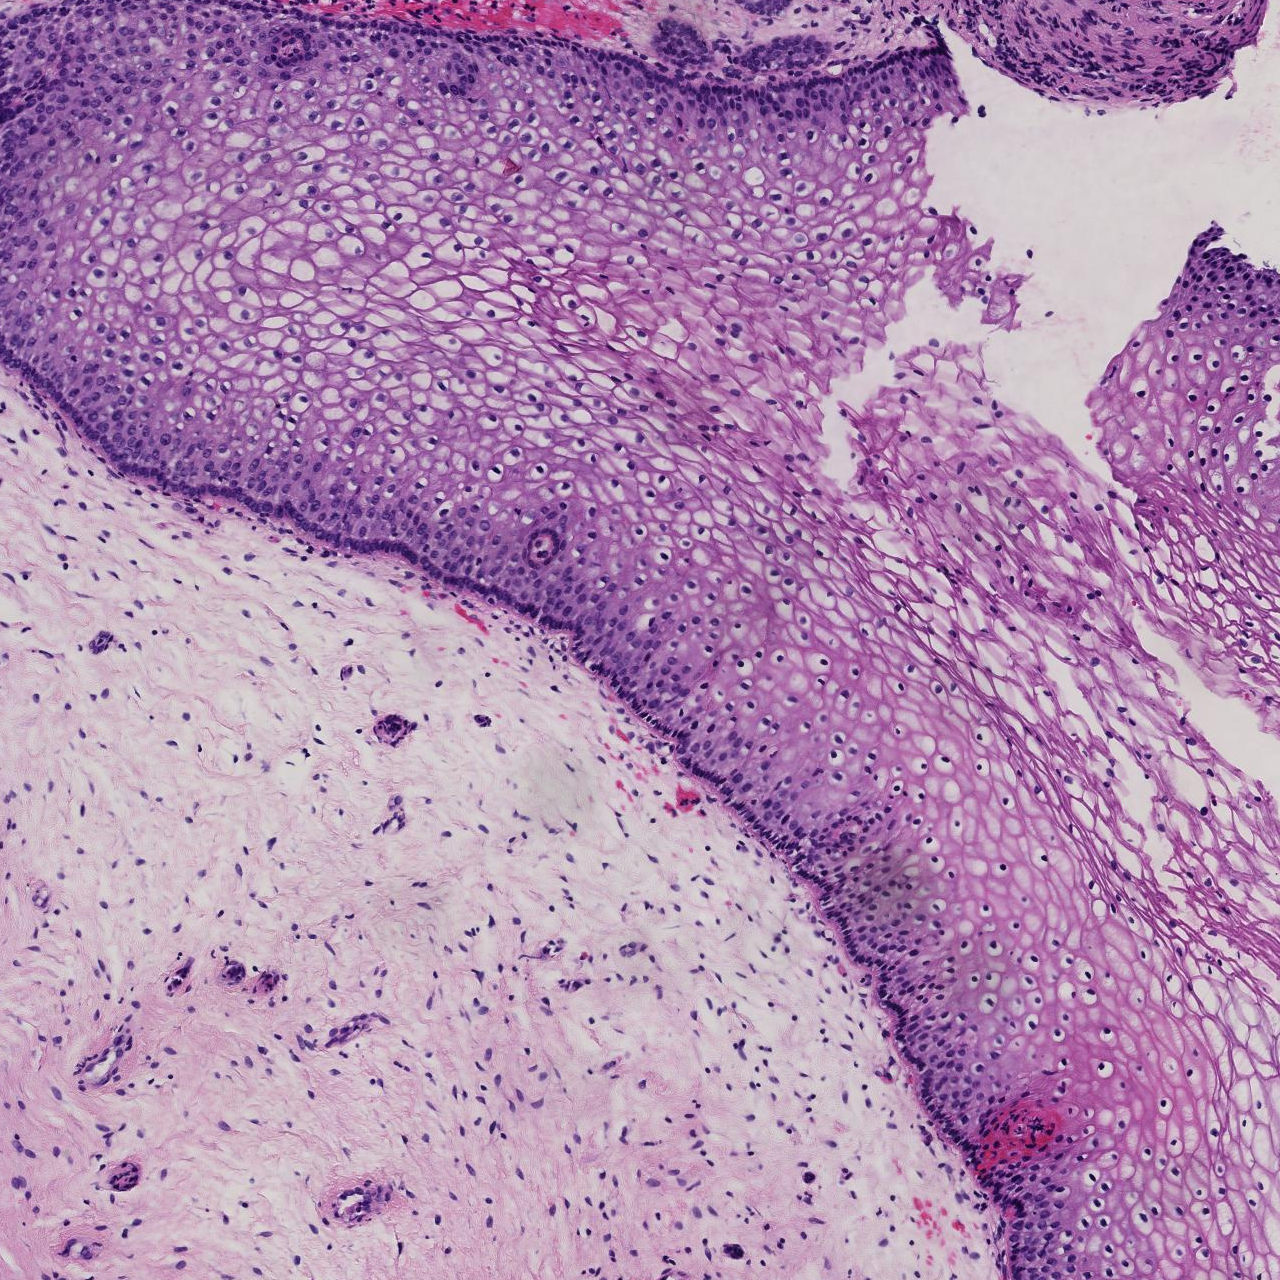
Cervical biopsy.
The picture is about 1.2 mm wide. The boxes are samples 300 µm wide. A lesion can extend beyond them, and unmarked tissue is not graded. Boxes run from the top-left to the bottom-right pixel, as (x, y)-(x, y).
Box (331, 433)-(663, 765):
Benign (normal or subnormal).
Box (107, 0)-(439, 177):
Benign (normal or subnormal).
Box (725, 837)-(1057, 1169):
Benign (normal or subnormal).